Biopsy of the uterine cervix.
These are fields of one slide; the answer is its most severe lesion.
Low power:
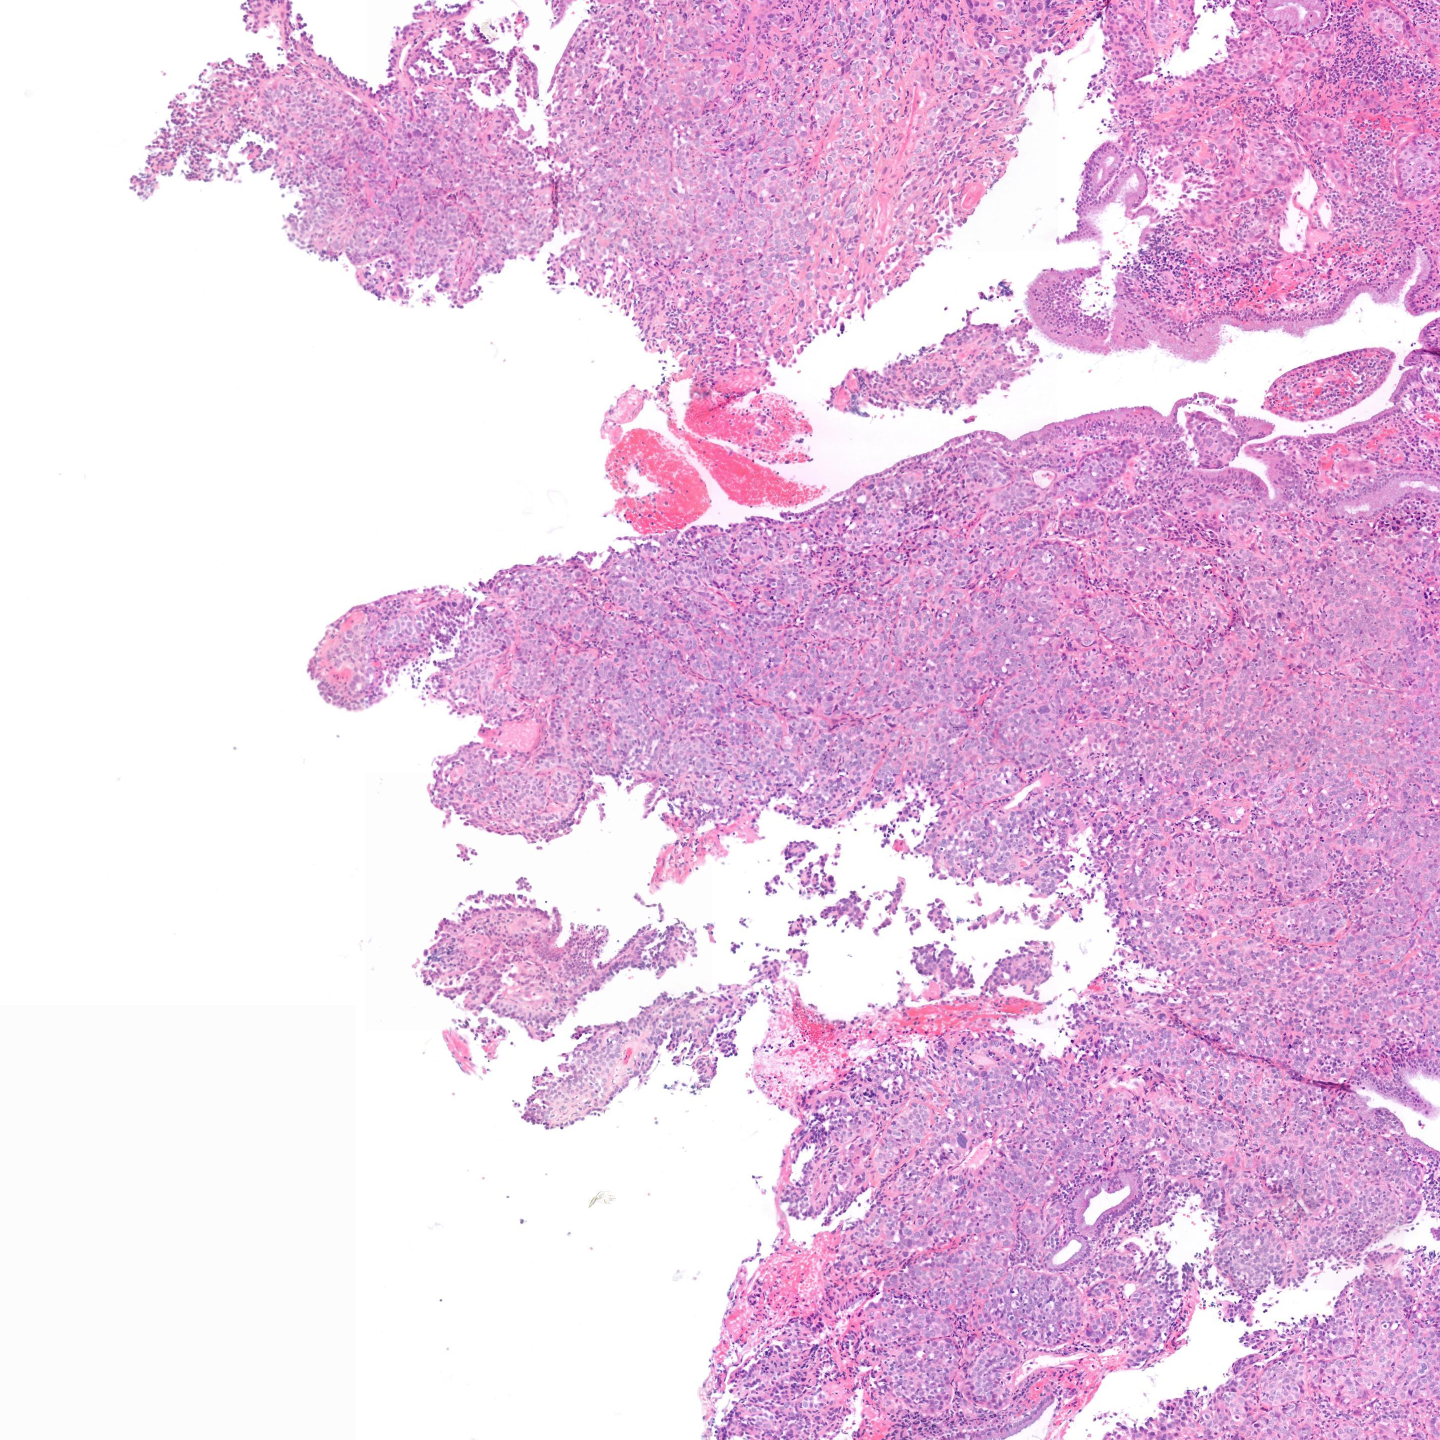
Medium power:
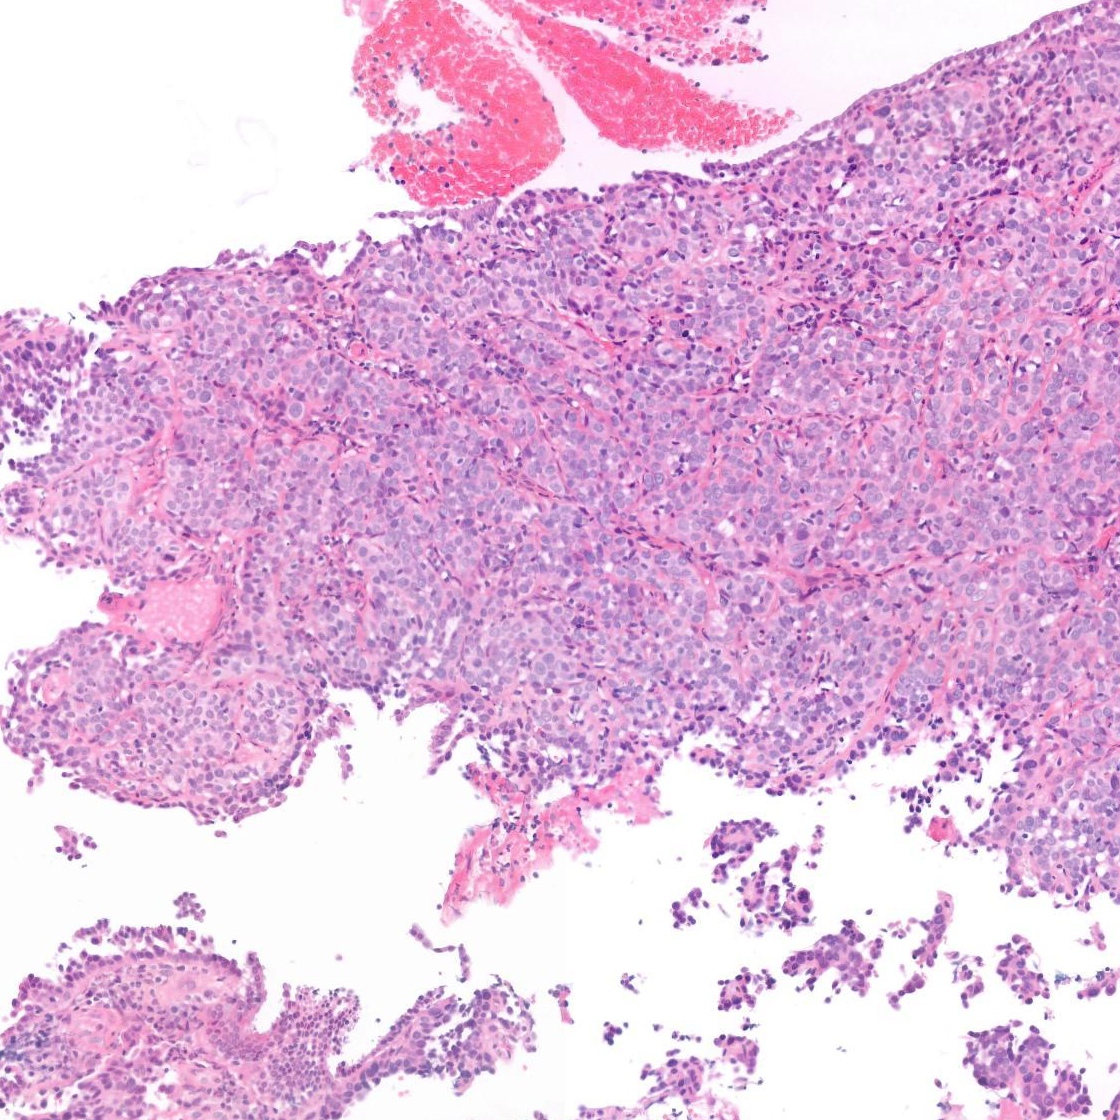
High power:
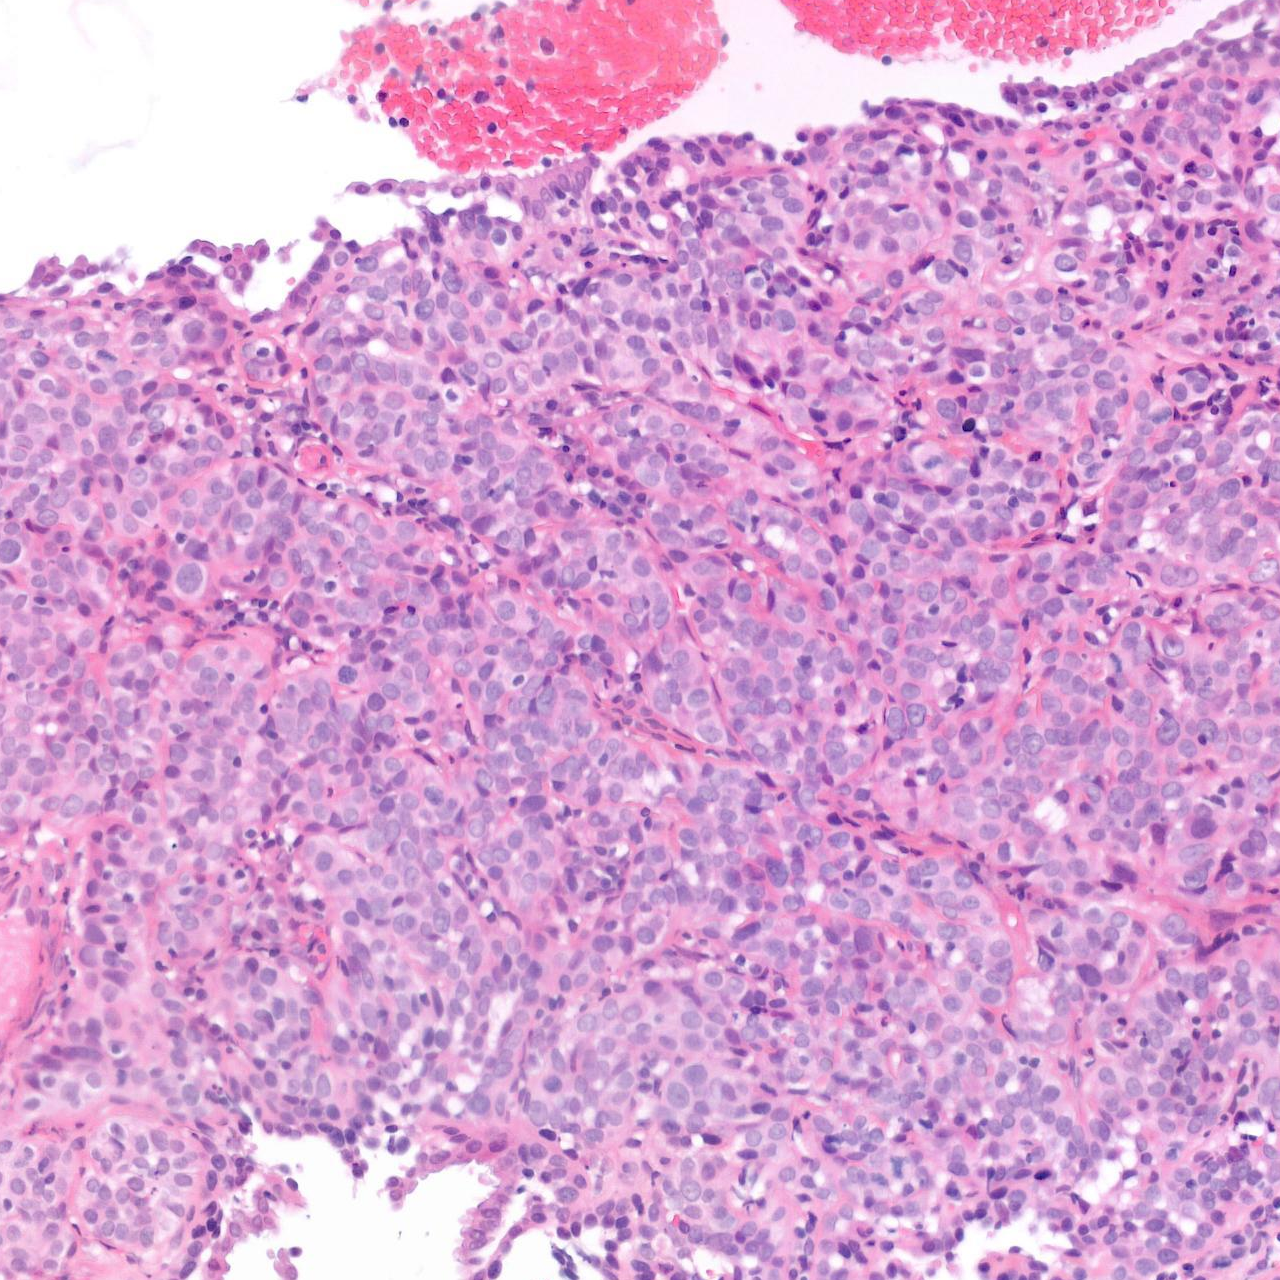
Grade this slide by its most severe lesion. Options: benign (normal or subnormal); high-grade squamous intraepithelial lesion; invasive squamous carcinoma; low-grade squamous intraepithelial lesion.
Invasive squamous carcinoma.